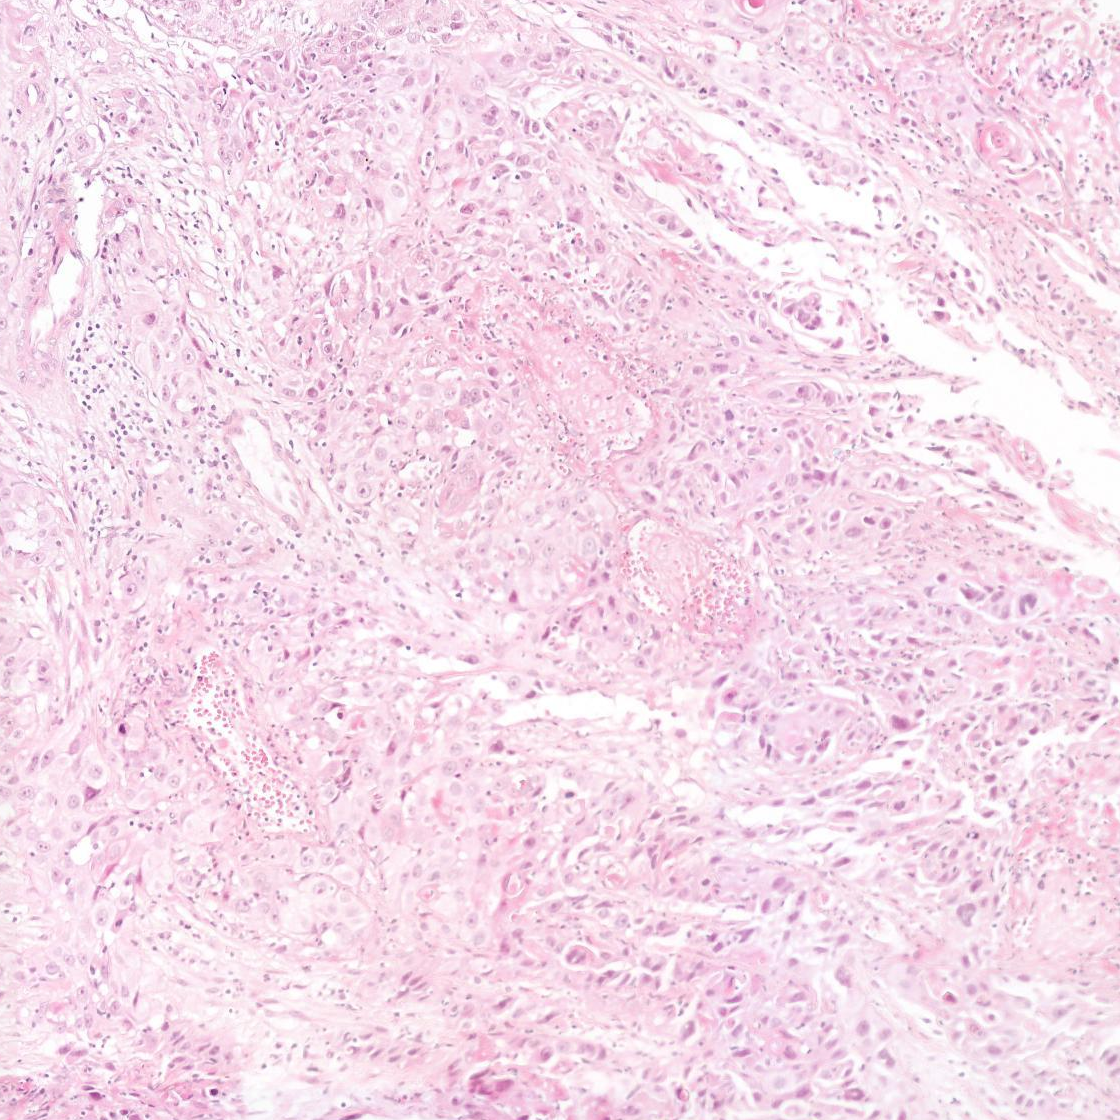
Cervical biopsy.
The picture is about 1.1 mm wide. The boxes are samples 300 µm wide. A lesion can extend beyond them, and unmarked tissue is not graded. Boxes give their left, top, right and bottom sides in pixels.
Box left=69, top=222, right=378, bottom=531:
Invasive squamous carcinoma.
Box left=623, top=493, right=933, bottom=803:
Invasive squamous carcinoma.